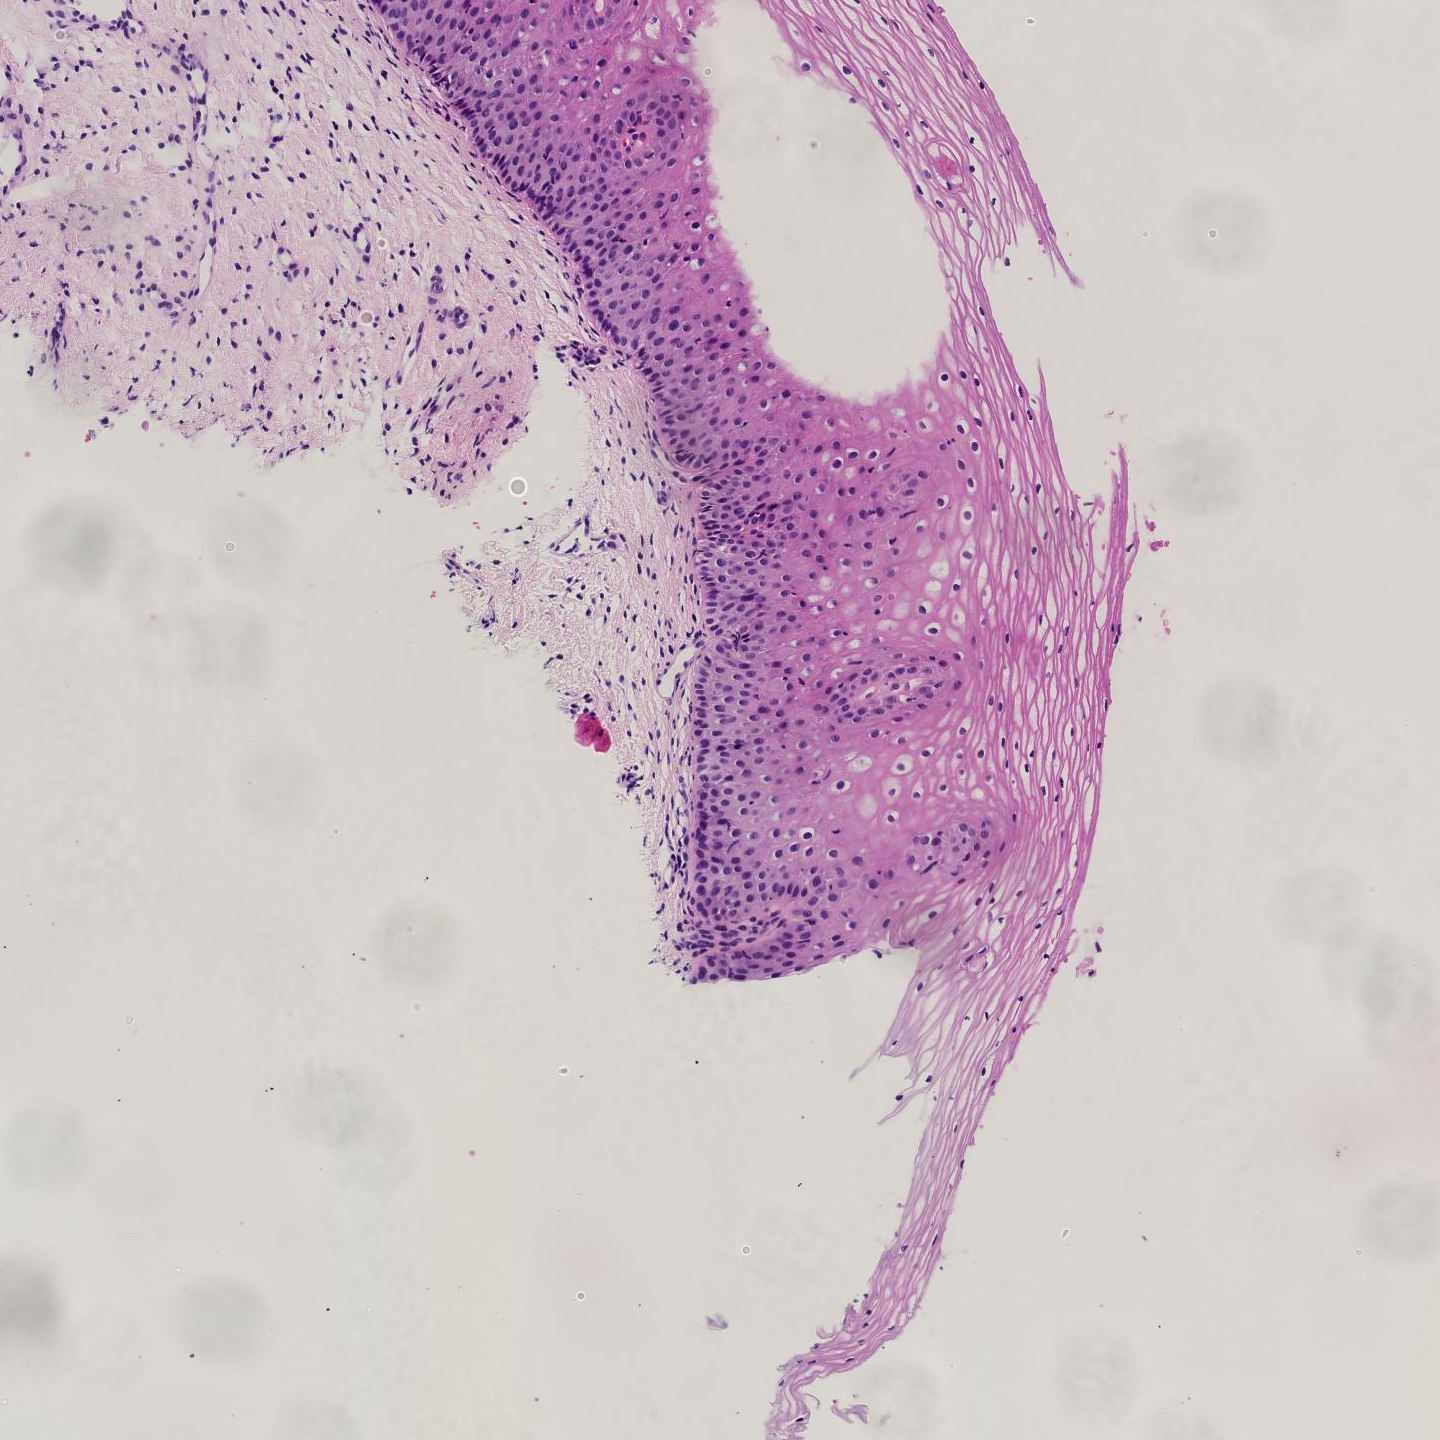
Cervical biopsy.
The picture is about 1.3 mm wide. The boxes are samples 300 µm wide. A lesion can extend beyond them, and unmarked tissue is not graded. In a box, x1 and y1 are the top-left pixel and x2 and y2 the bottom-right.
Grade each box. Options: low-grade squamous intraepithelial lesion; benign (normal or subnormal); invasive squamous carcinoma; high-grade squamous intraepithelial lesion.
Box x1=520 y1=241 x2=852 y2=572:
Benign (normal or subnormal).
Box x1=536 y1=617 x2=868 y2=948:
Benign (normal or subnormal).